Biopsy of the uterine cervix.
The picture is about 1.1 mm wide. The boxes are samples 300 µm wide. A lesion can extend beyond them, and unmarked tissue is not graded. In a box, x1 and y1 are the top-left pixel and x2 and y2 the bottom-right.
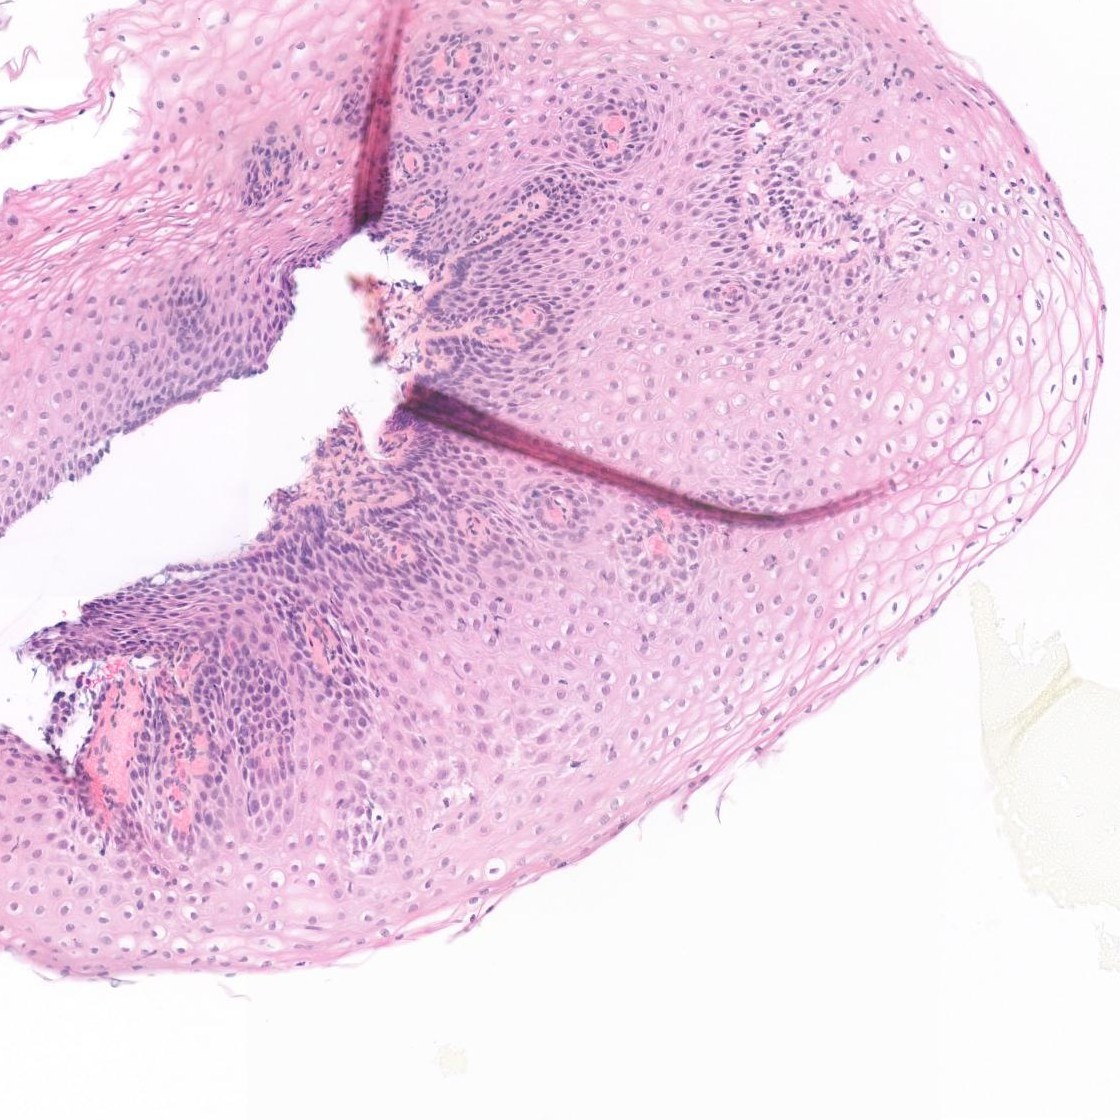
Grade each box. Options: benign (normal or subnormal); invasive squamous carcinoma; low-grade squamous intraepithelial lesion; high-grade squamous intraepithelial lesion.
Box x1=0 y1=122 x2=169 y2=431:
Benign (normal or subnormal).
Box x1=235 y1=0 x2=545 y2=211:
Benign (normal or subnormal).
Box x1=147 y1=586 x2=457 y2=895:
Benign (normal or subnormal).
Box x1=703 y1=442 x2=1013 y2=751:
Benign (normal or subnormal).
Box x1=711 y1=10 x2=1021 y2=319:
Benign (normal or subnormal).